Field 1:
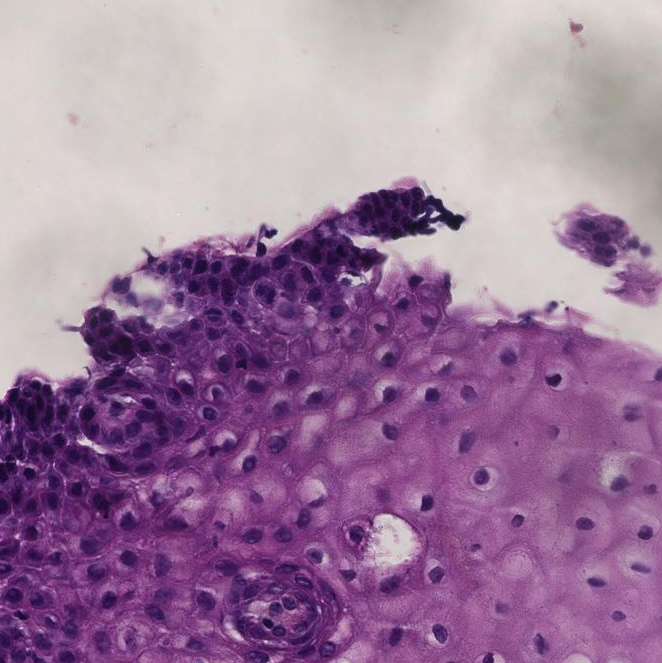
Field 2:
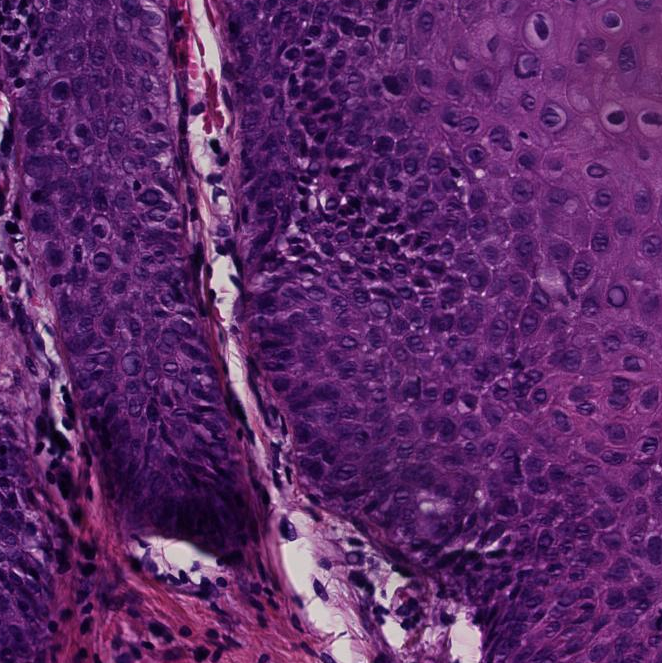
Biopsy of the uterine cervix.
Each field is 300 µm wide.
Field 1: benign (normal or subnormal).
Field 2: HSIL (high-grade squamous intraepithelial lesion).